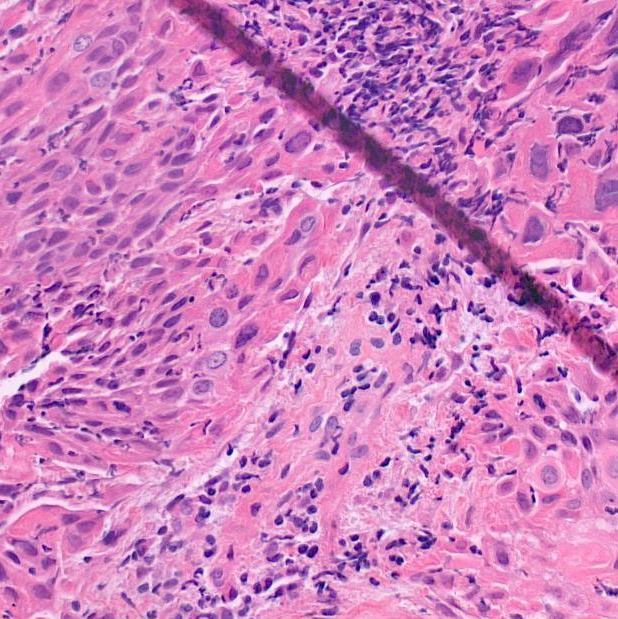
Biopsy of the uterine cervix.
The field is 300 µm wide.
Invasive squamous carcinoma.